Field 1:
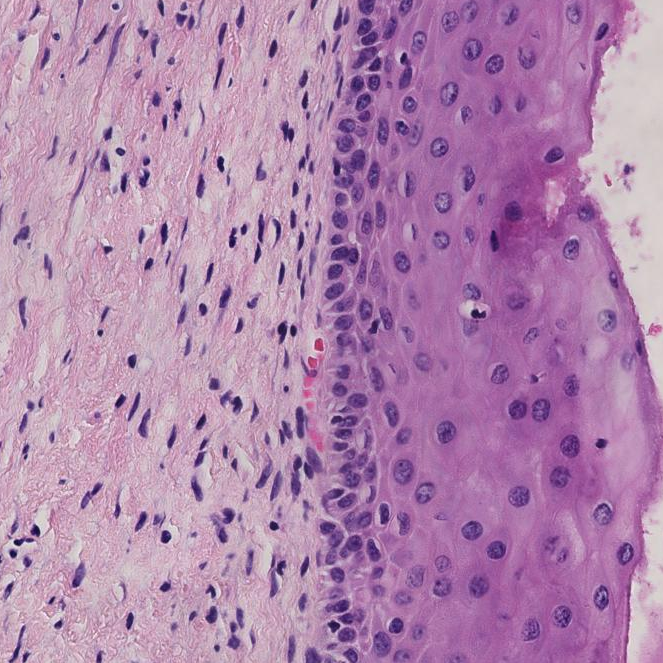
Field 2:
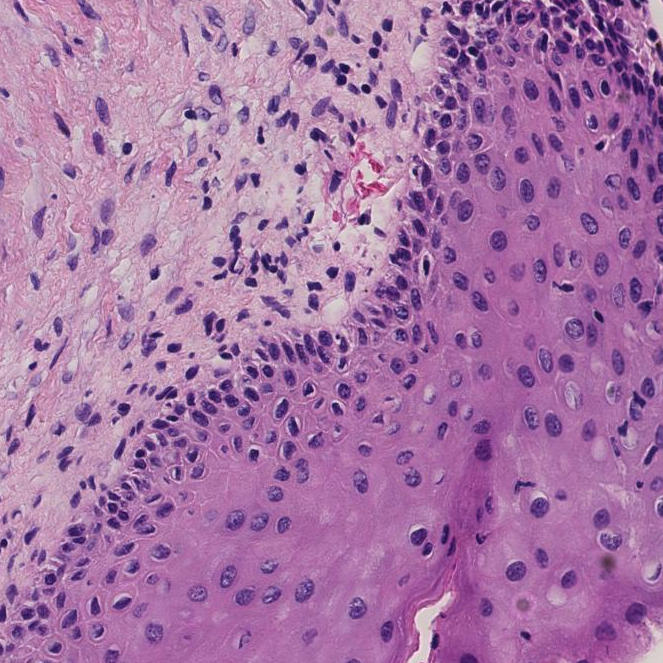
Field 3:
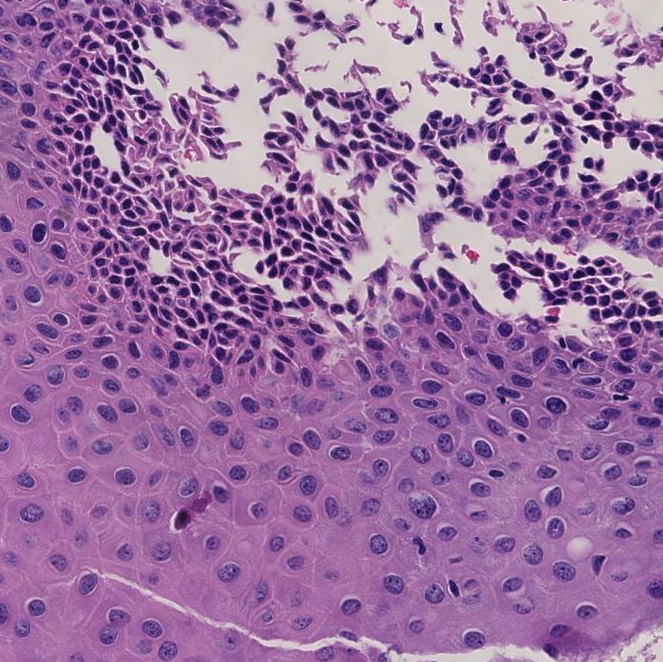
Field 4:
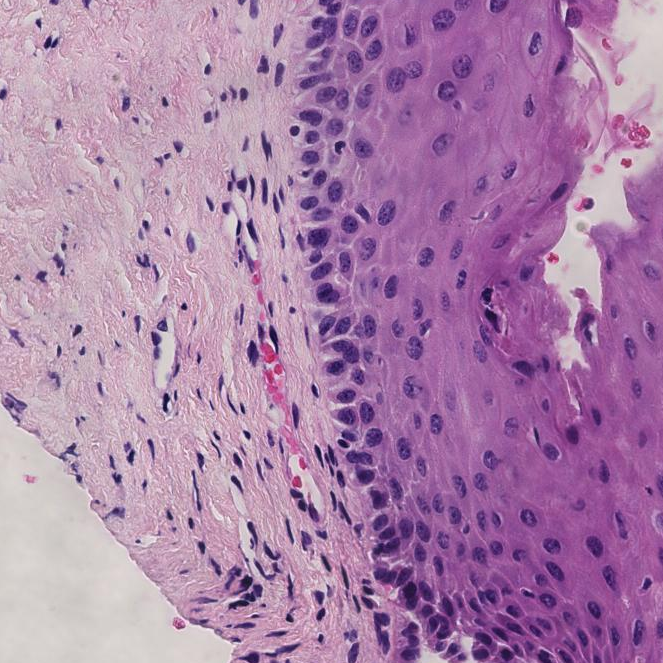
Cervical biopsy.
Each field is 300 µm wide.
Field 1: benign (normal or subnormal).
Field 2: benign (normal or subnormal).
Field 3: benign (normal or subnormal).
Field 4: benign (normal or subnormal).